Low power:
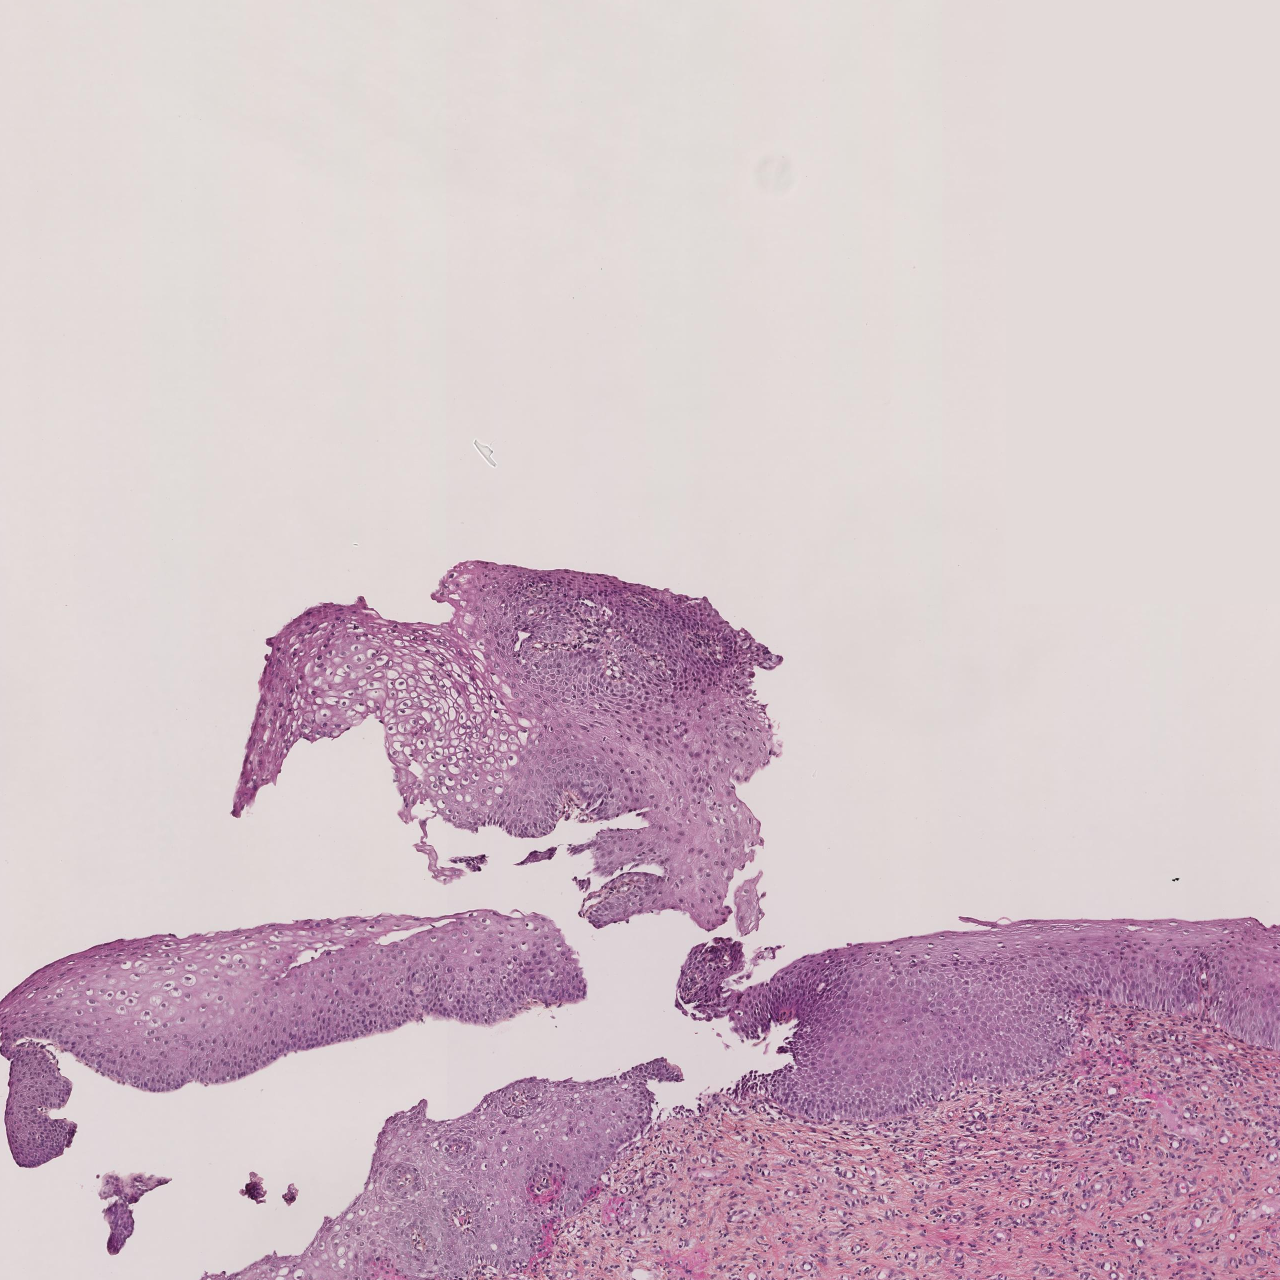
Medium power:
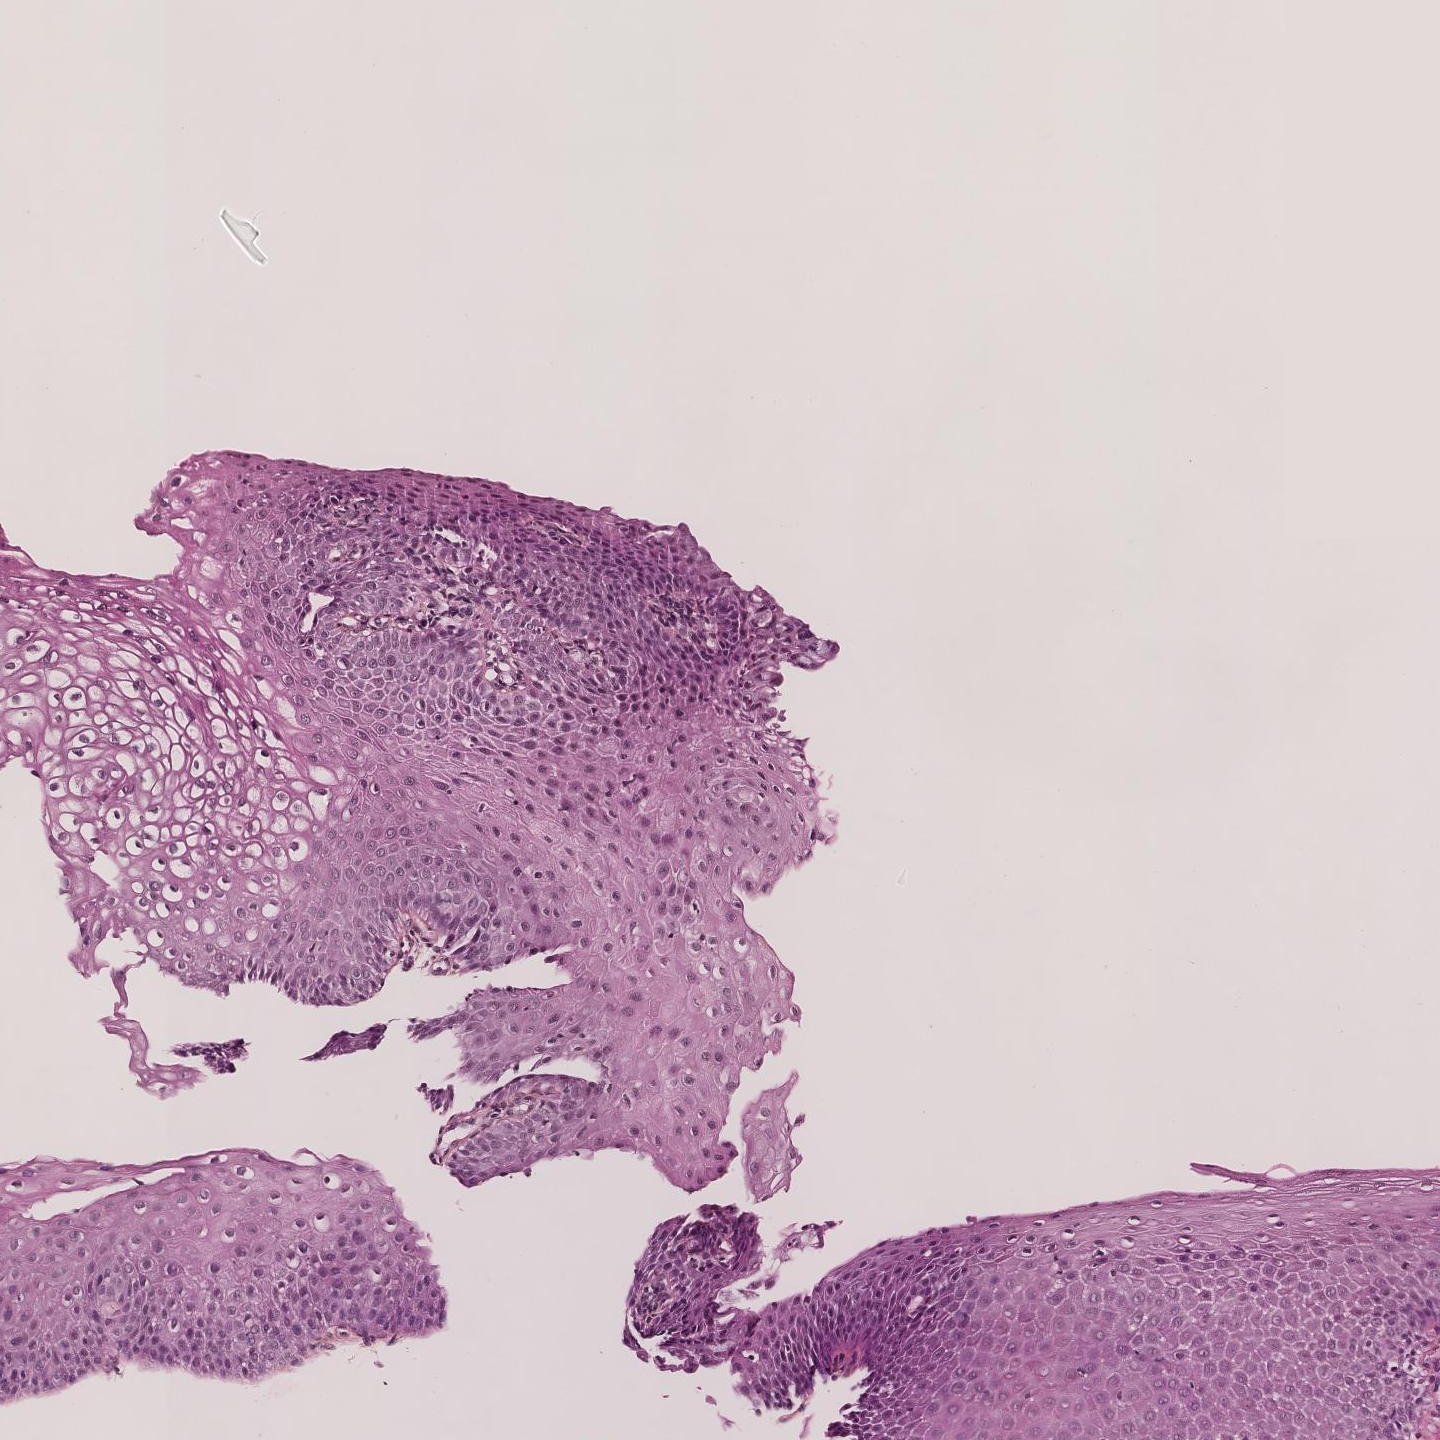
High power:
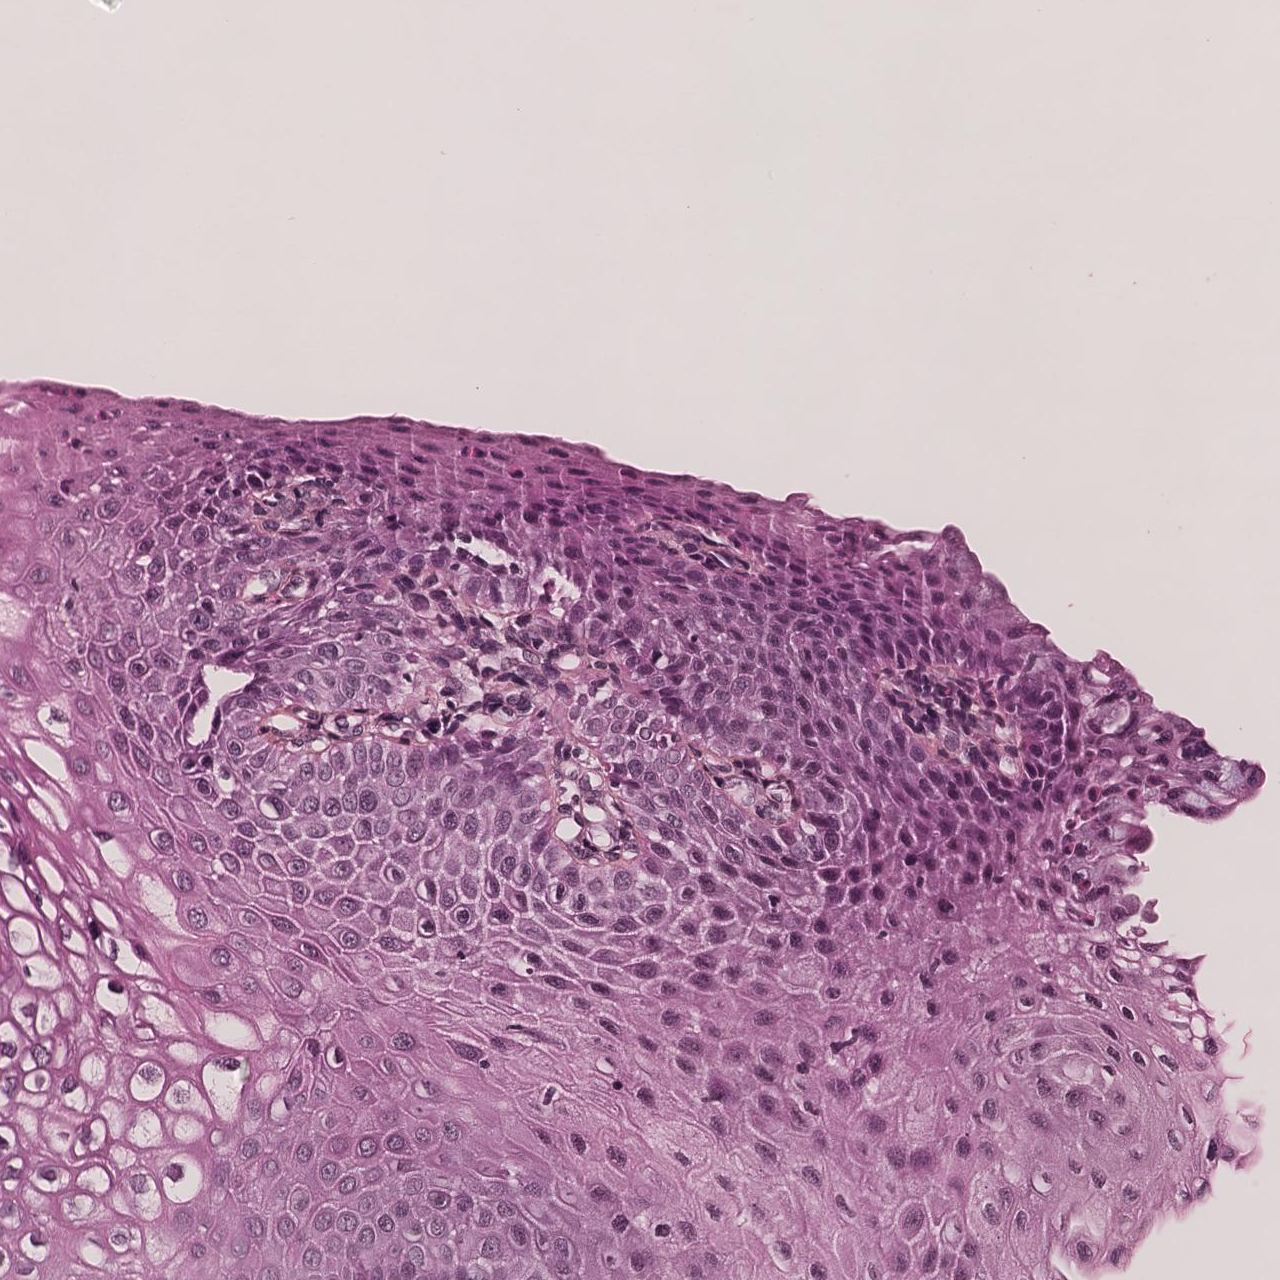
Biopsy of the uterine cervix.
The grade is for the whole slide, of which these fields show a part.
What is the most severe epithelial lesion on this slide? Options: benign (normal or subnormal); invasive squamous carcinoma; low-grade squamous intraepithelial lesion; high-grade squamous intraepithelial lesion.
High-grade squamous intraepithelial lesion.